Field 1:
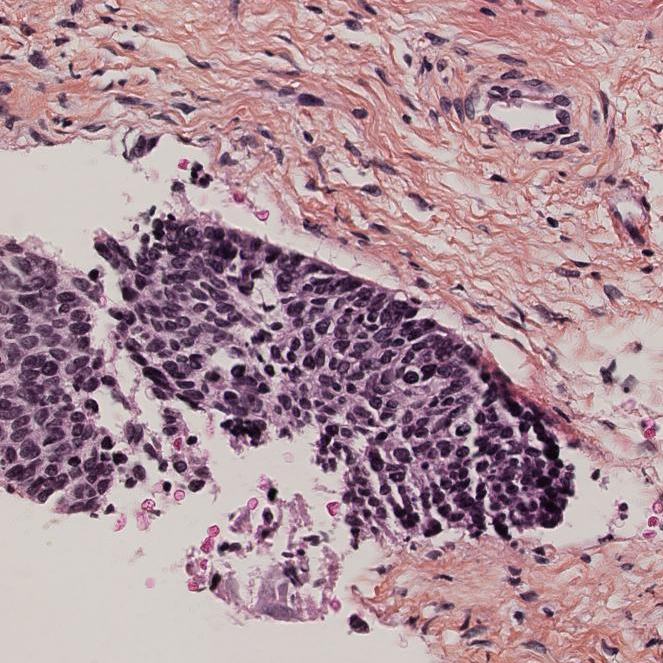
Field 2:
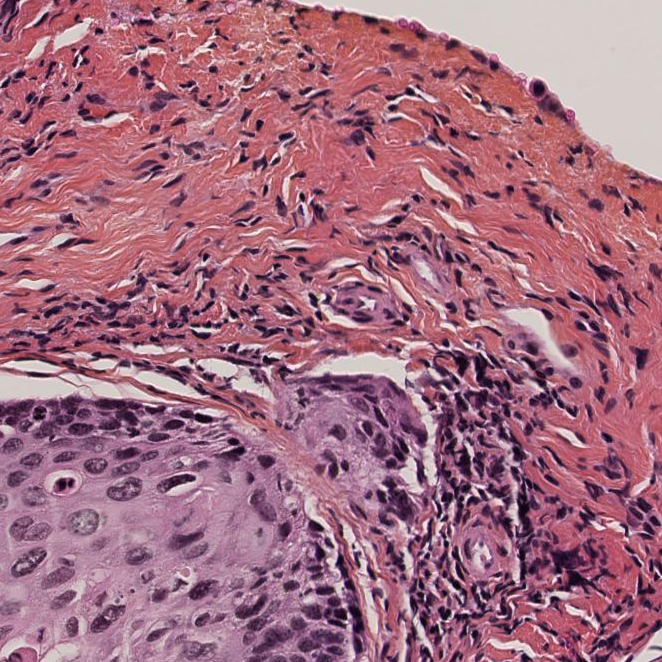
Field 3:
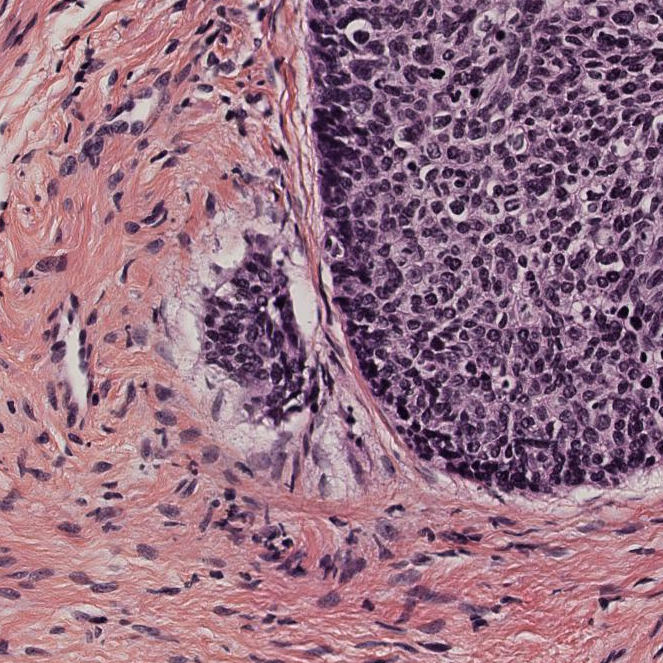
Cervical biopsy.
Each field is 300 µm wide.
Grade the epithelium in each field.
Field 1: invasive cancer (squamous carcinoma).
Field 2: invasive cancer (squamous carcinoma).
Field 3: invasive cancer (squamous carcinoma).